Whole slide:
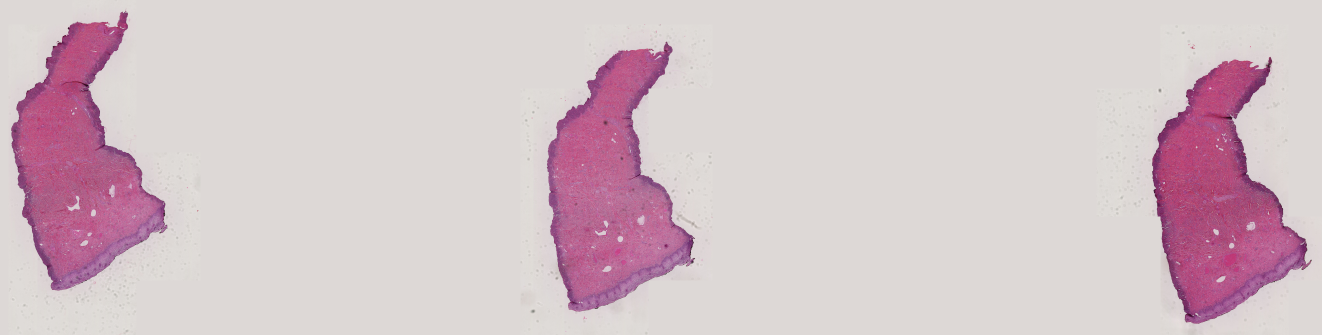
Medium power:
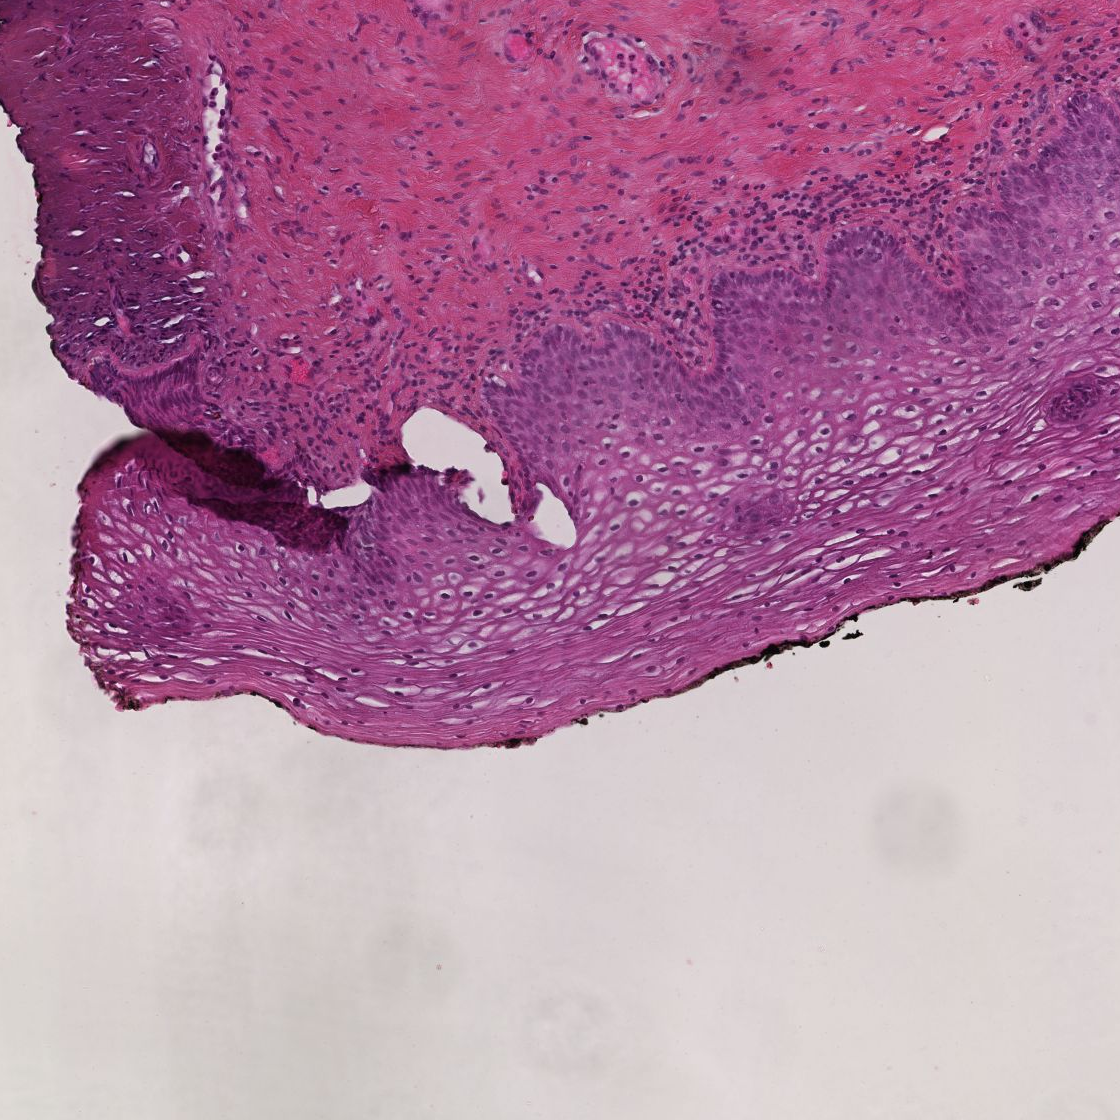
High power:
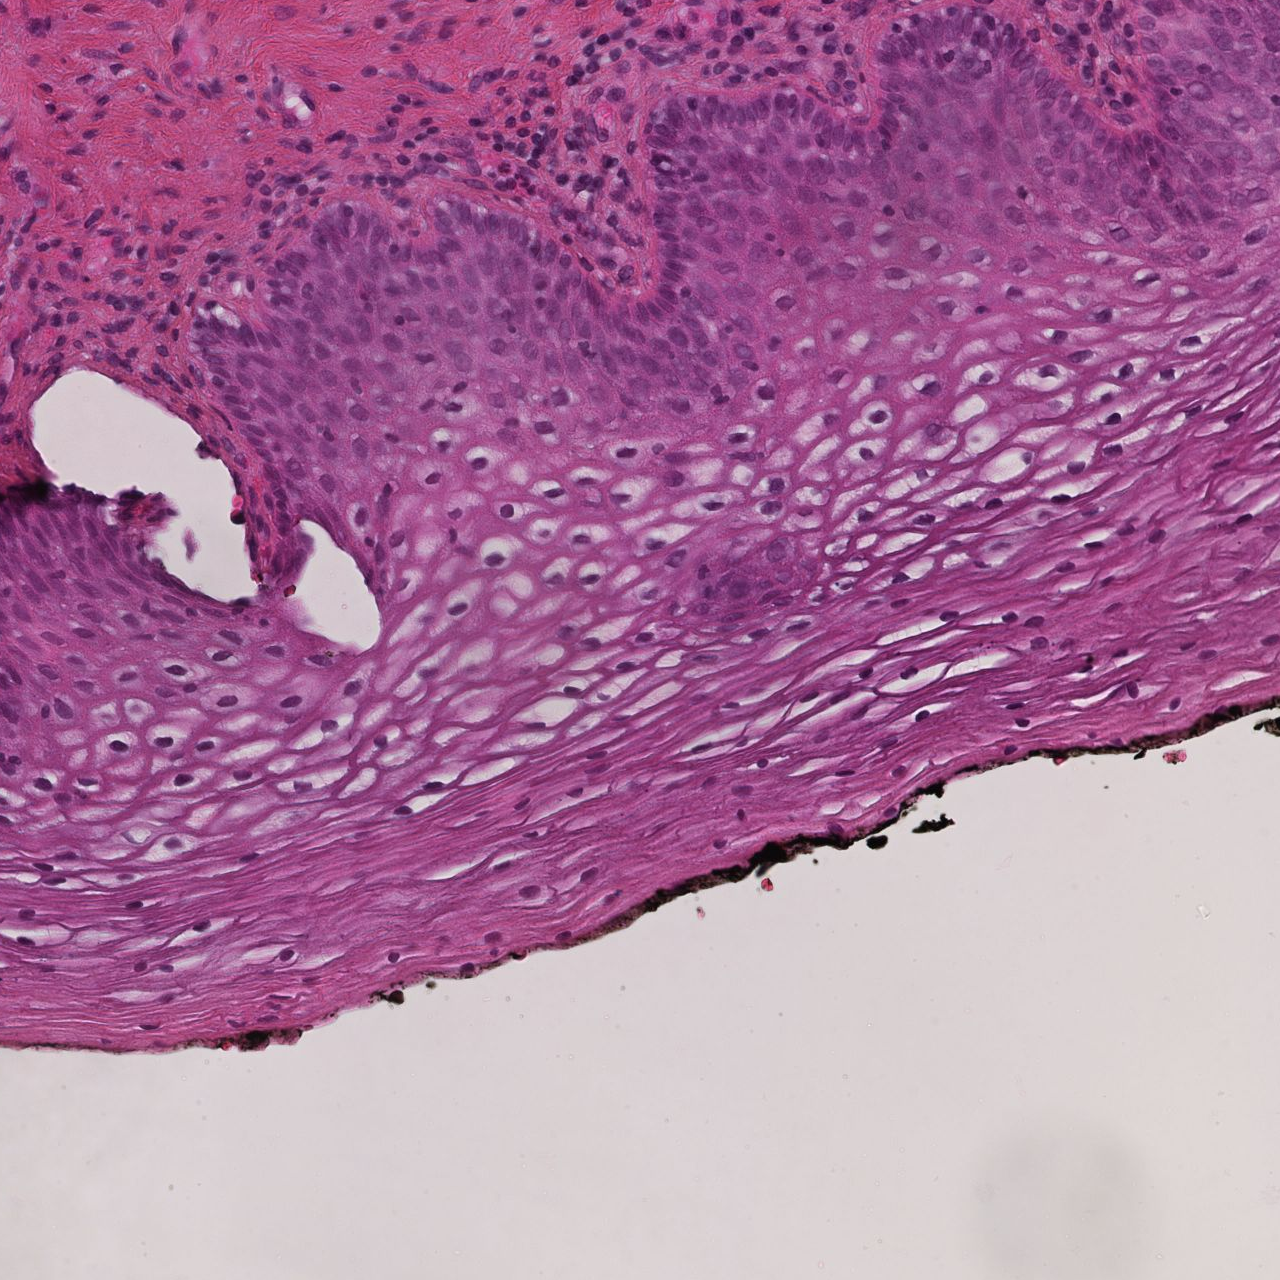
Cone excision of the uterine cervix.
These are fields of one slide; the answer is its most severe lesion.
Slide grade: benign (normal or subnormal).